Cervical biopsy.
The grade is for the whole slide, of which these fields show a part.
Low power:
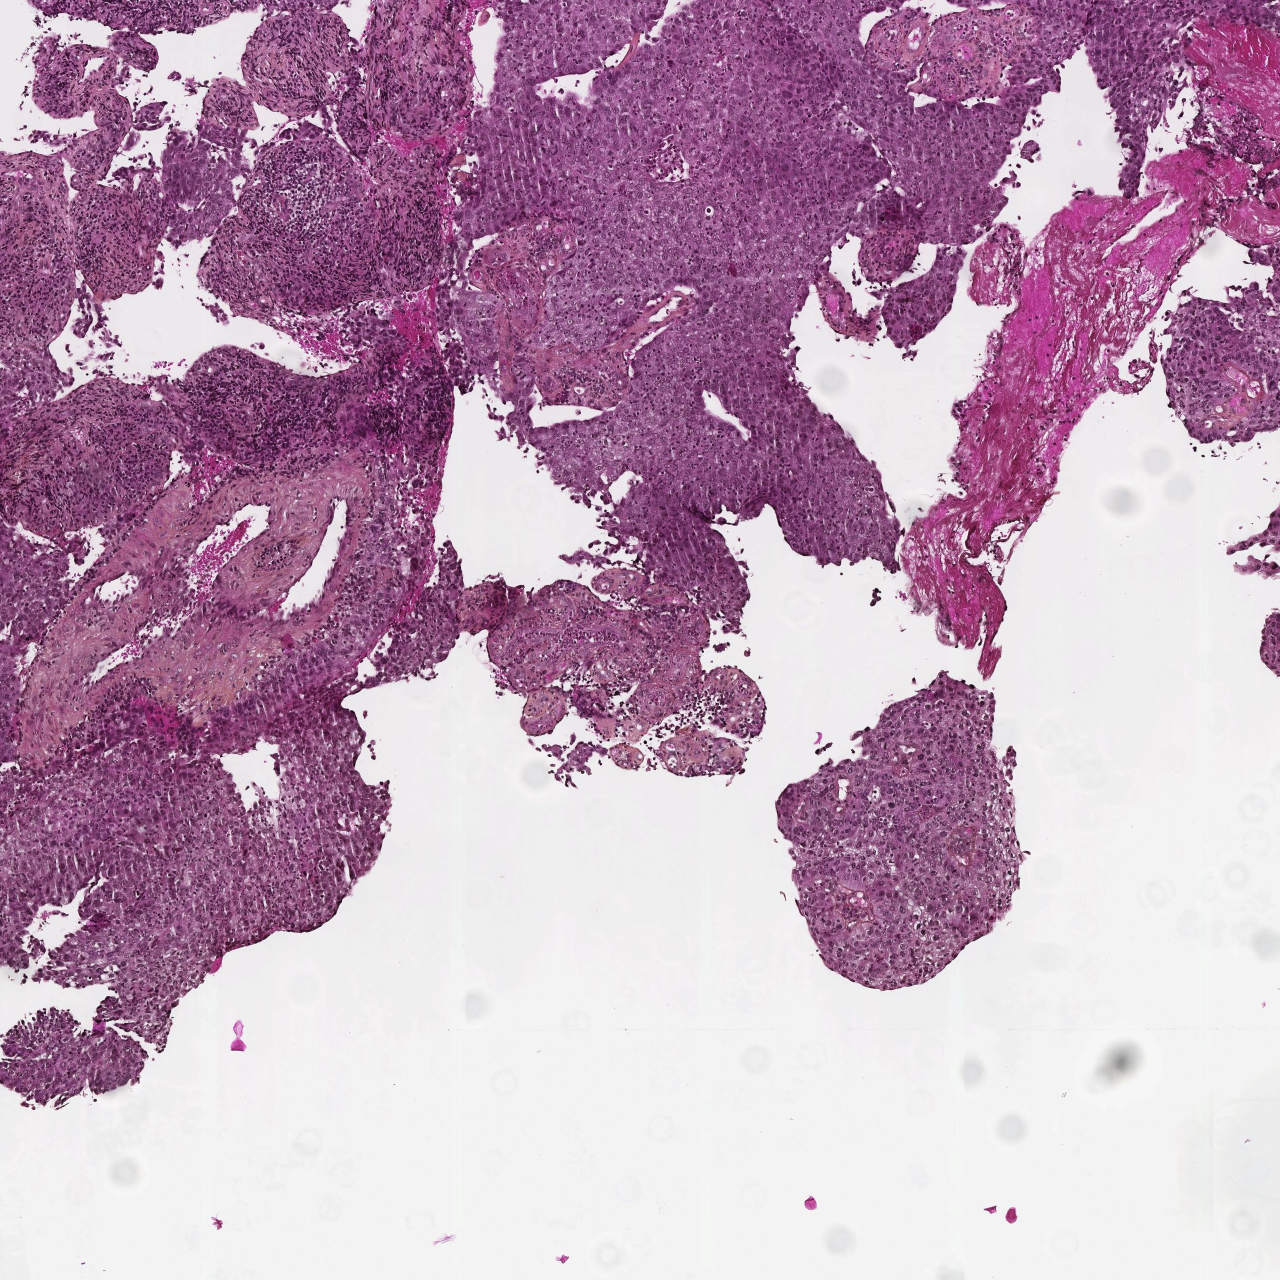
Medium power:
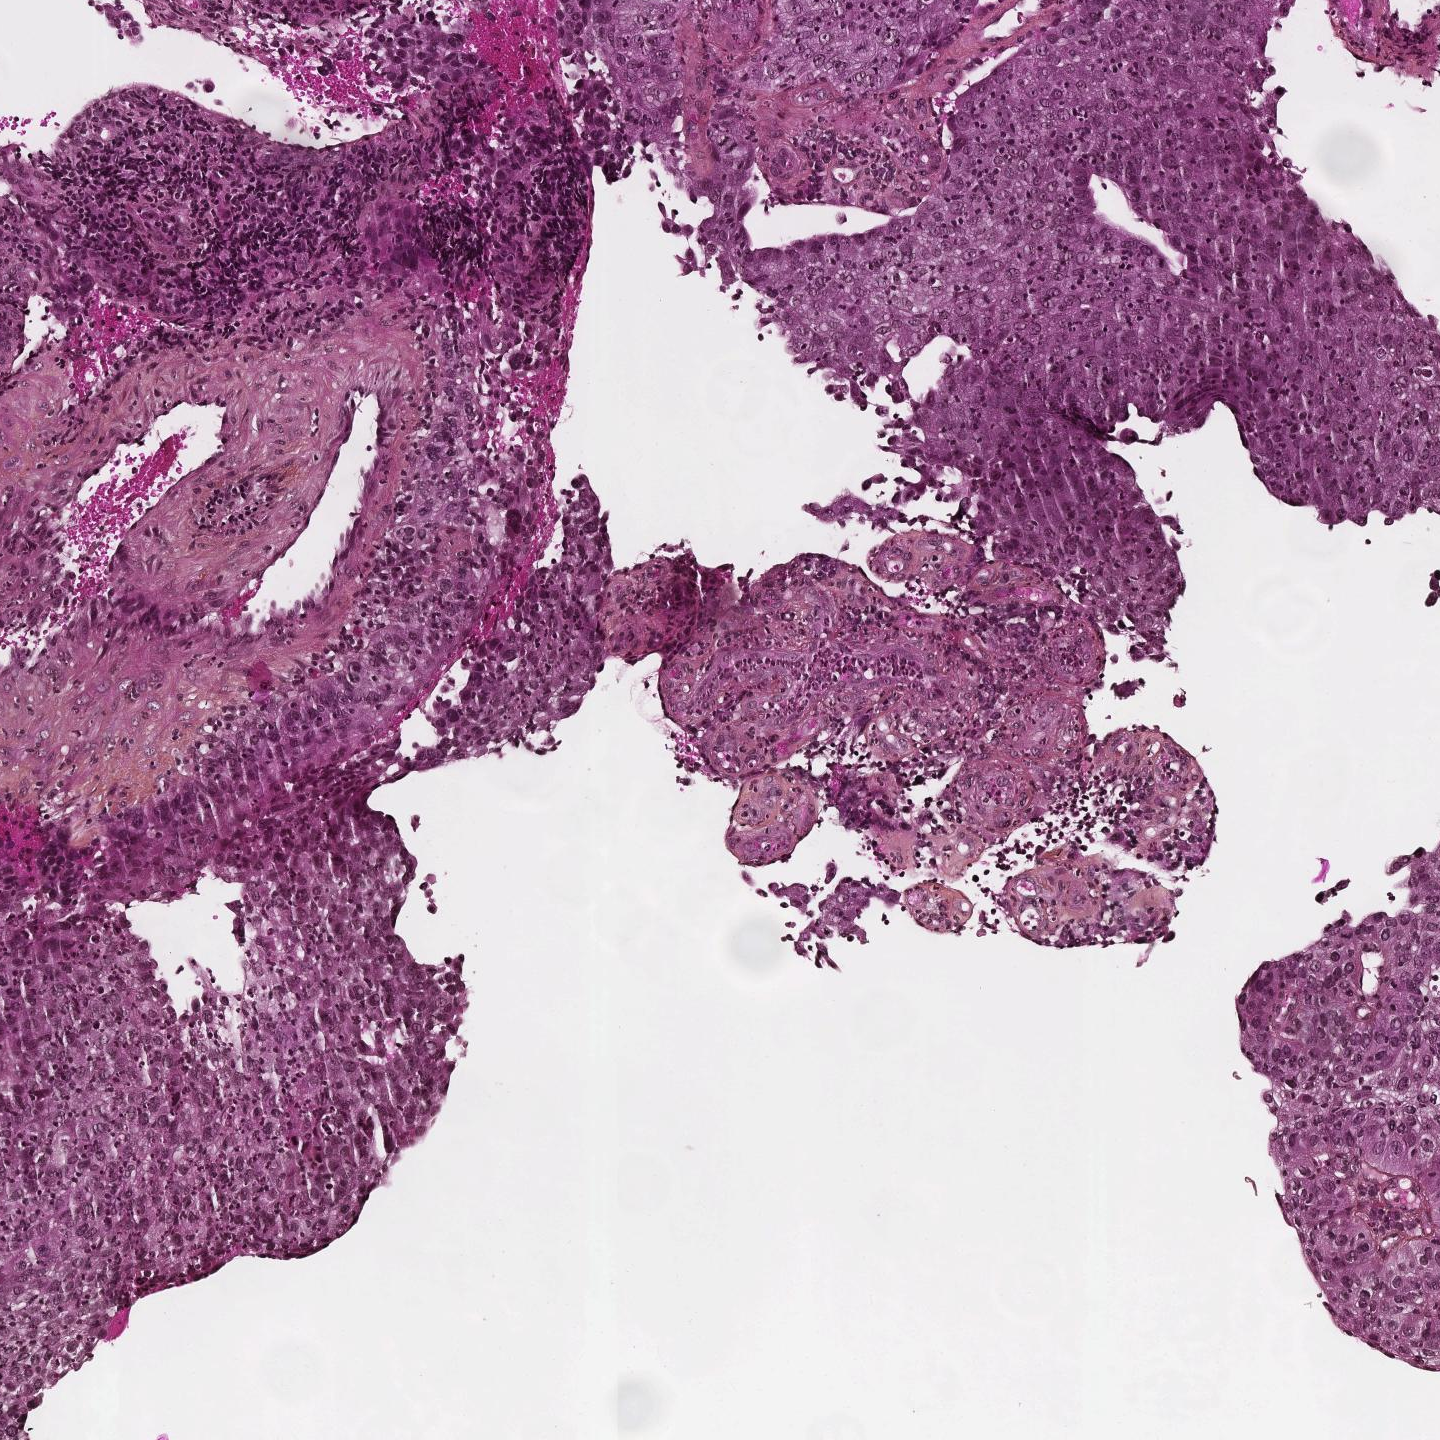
Invasive cancer (squamous carcinoma).